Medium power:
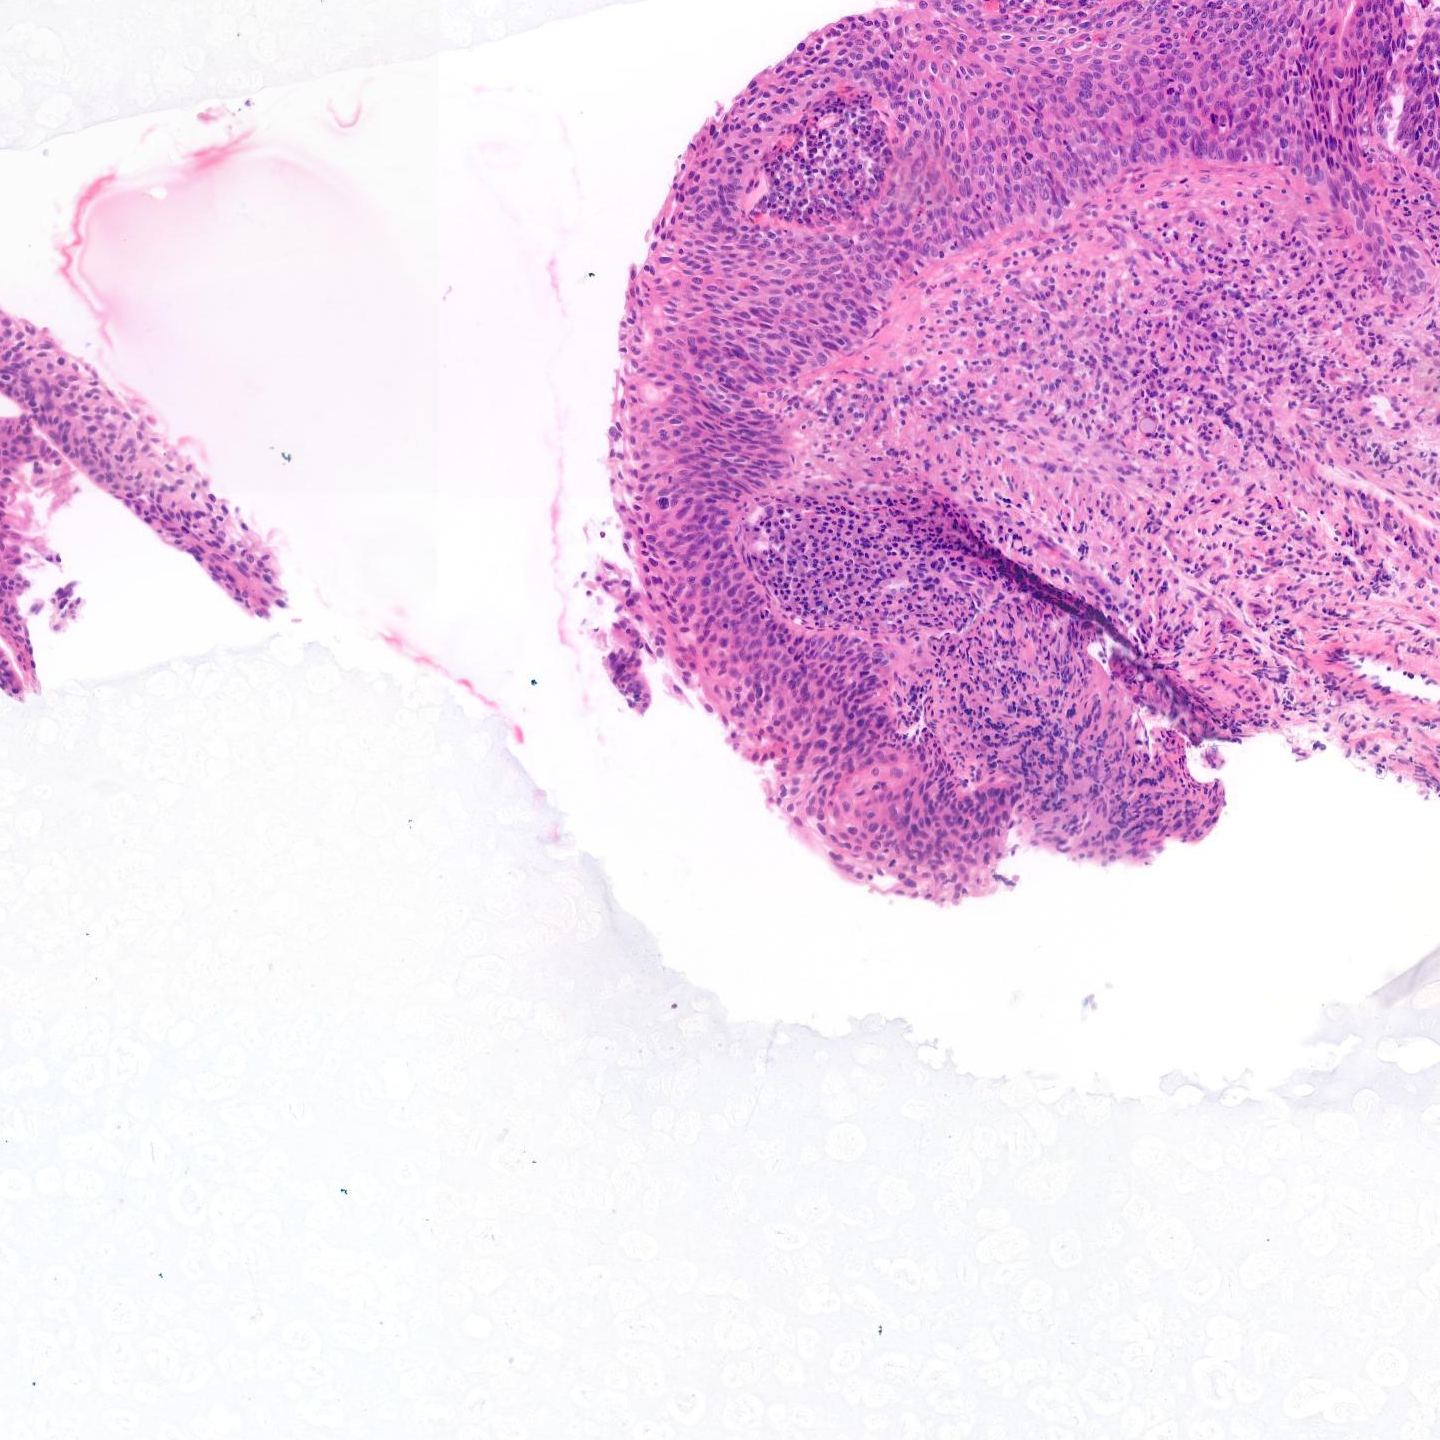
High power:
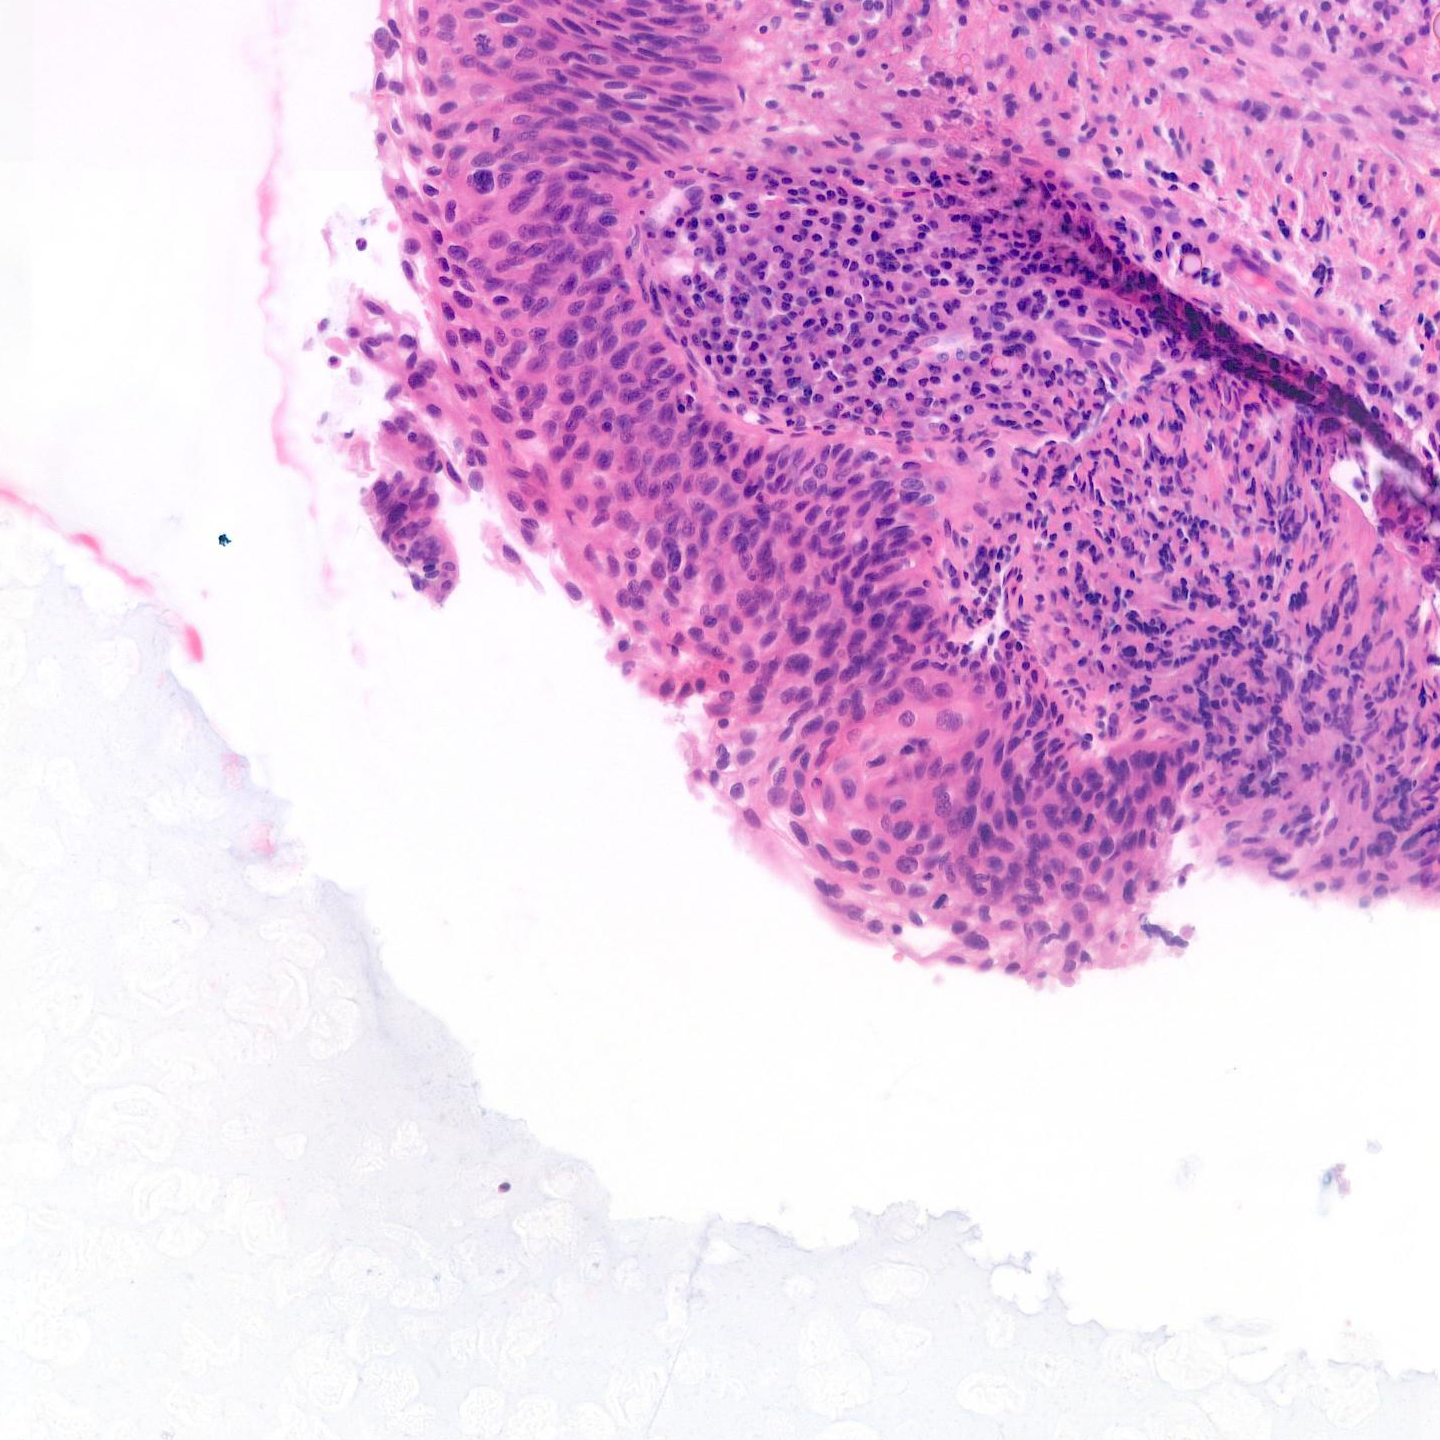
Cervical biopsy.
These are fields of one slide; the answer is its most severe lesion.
Most severe finding on the slide: HSIL (high-grade squamous intraepithelial lesion).